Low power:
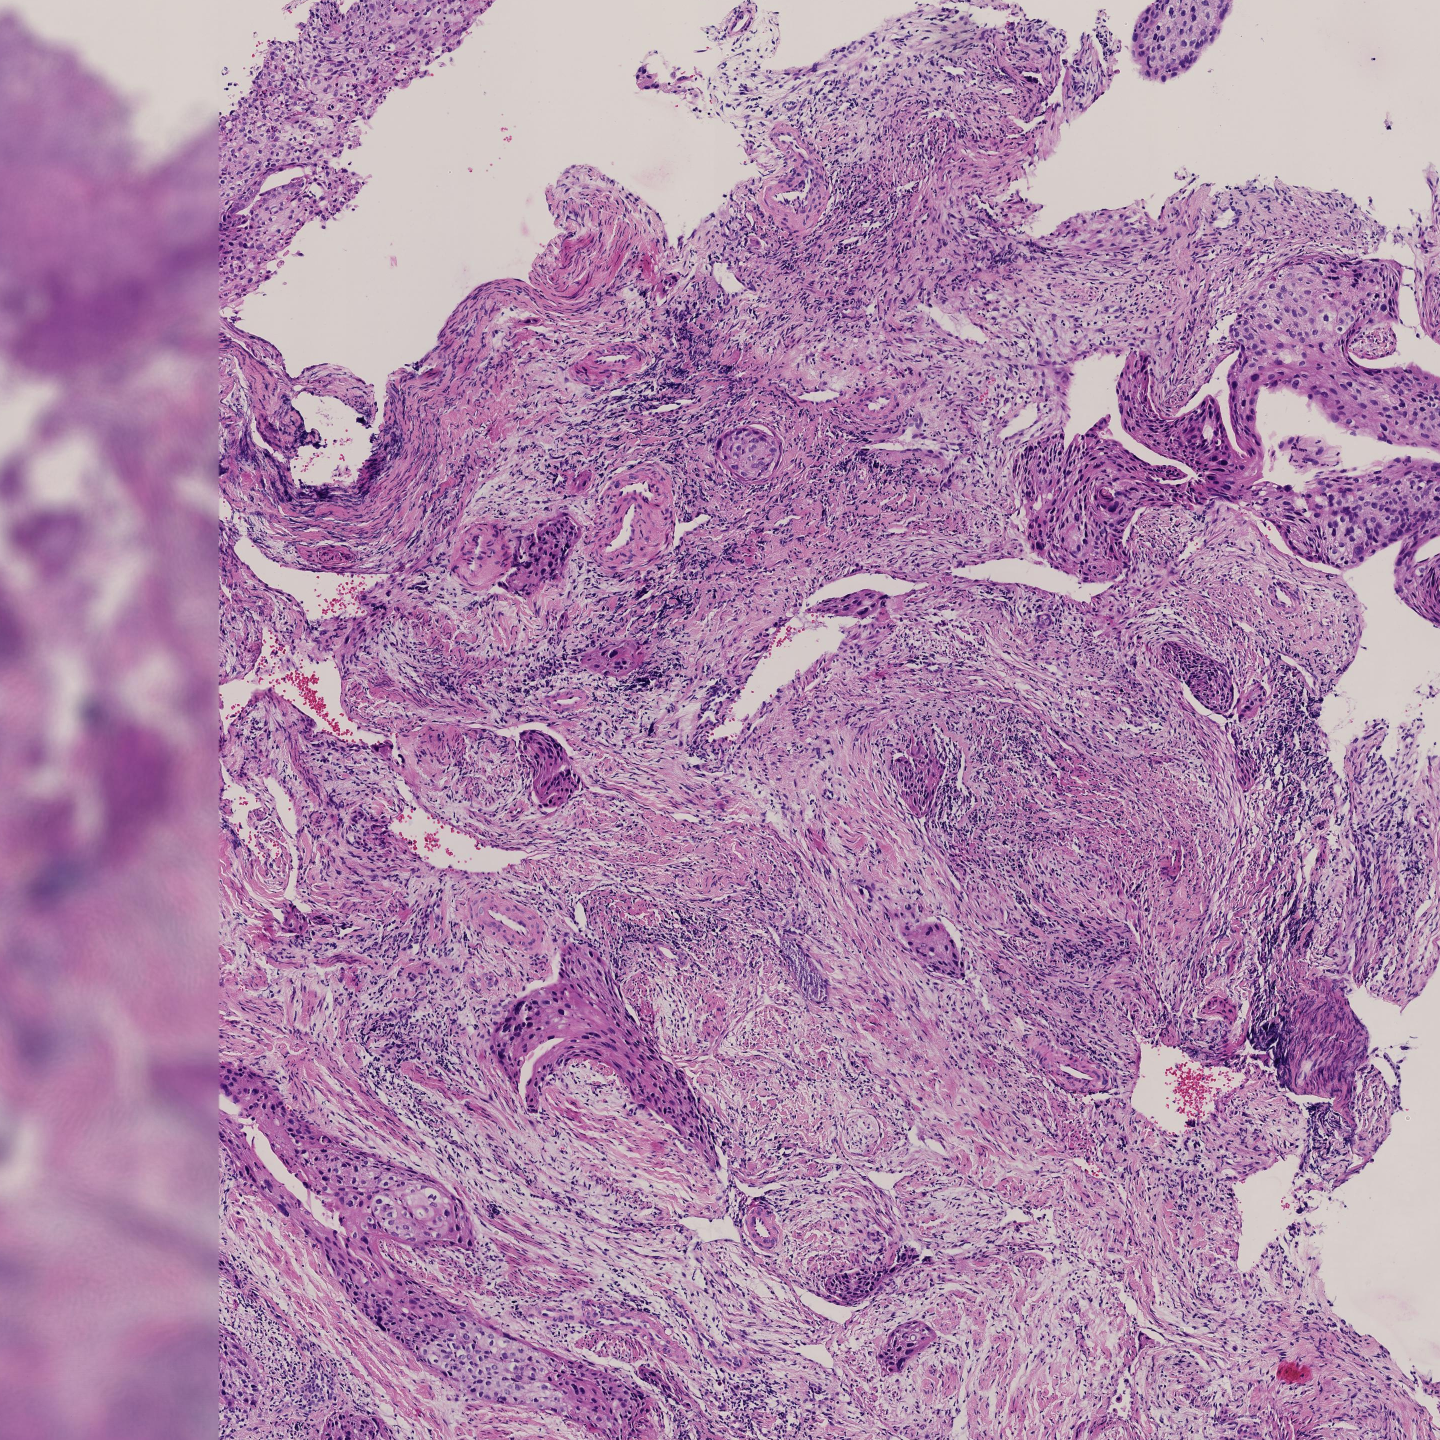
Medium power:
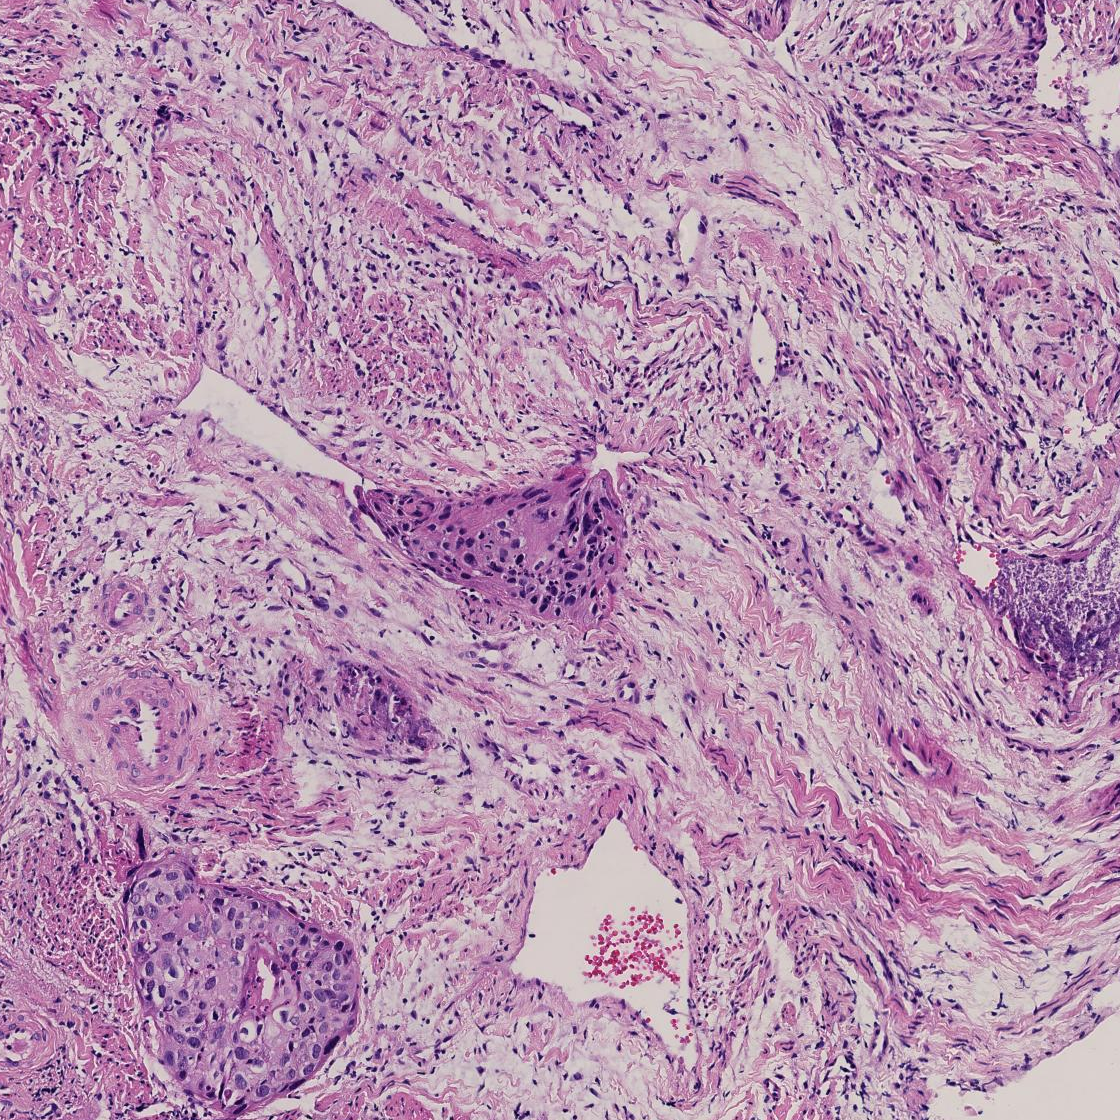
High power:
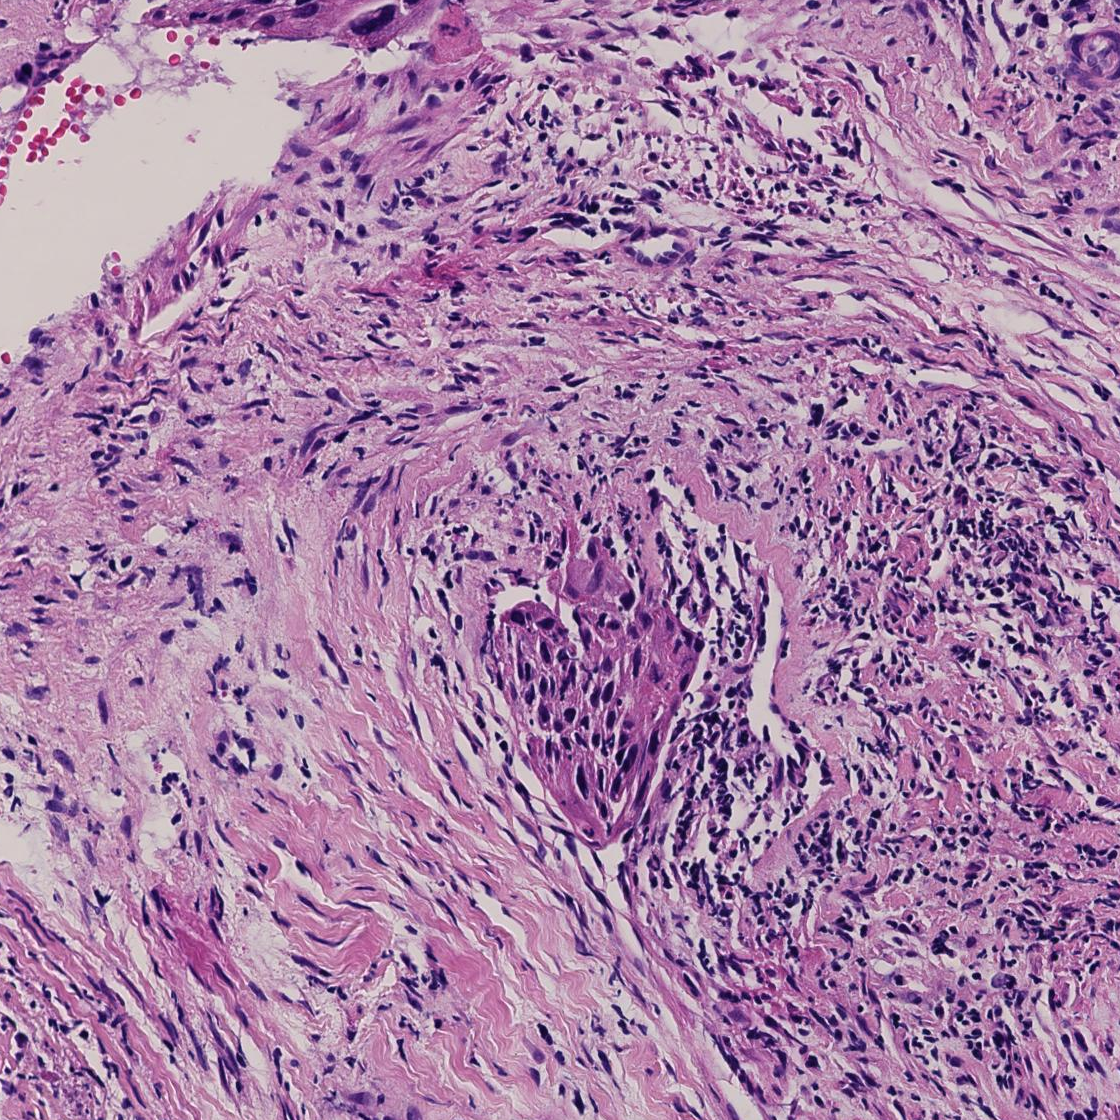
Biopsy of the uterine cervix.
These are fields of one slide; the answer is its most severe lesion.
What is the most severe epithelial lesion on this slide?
Slide grade: invasive cancer (squamous carcinoma).